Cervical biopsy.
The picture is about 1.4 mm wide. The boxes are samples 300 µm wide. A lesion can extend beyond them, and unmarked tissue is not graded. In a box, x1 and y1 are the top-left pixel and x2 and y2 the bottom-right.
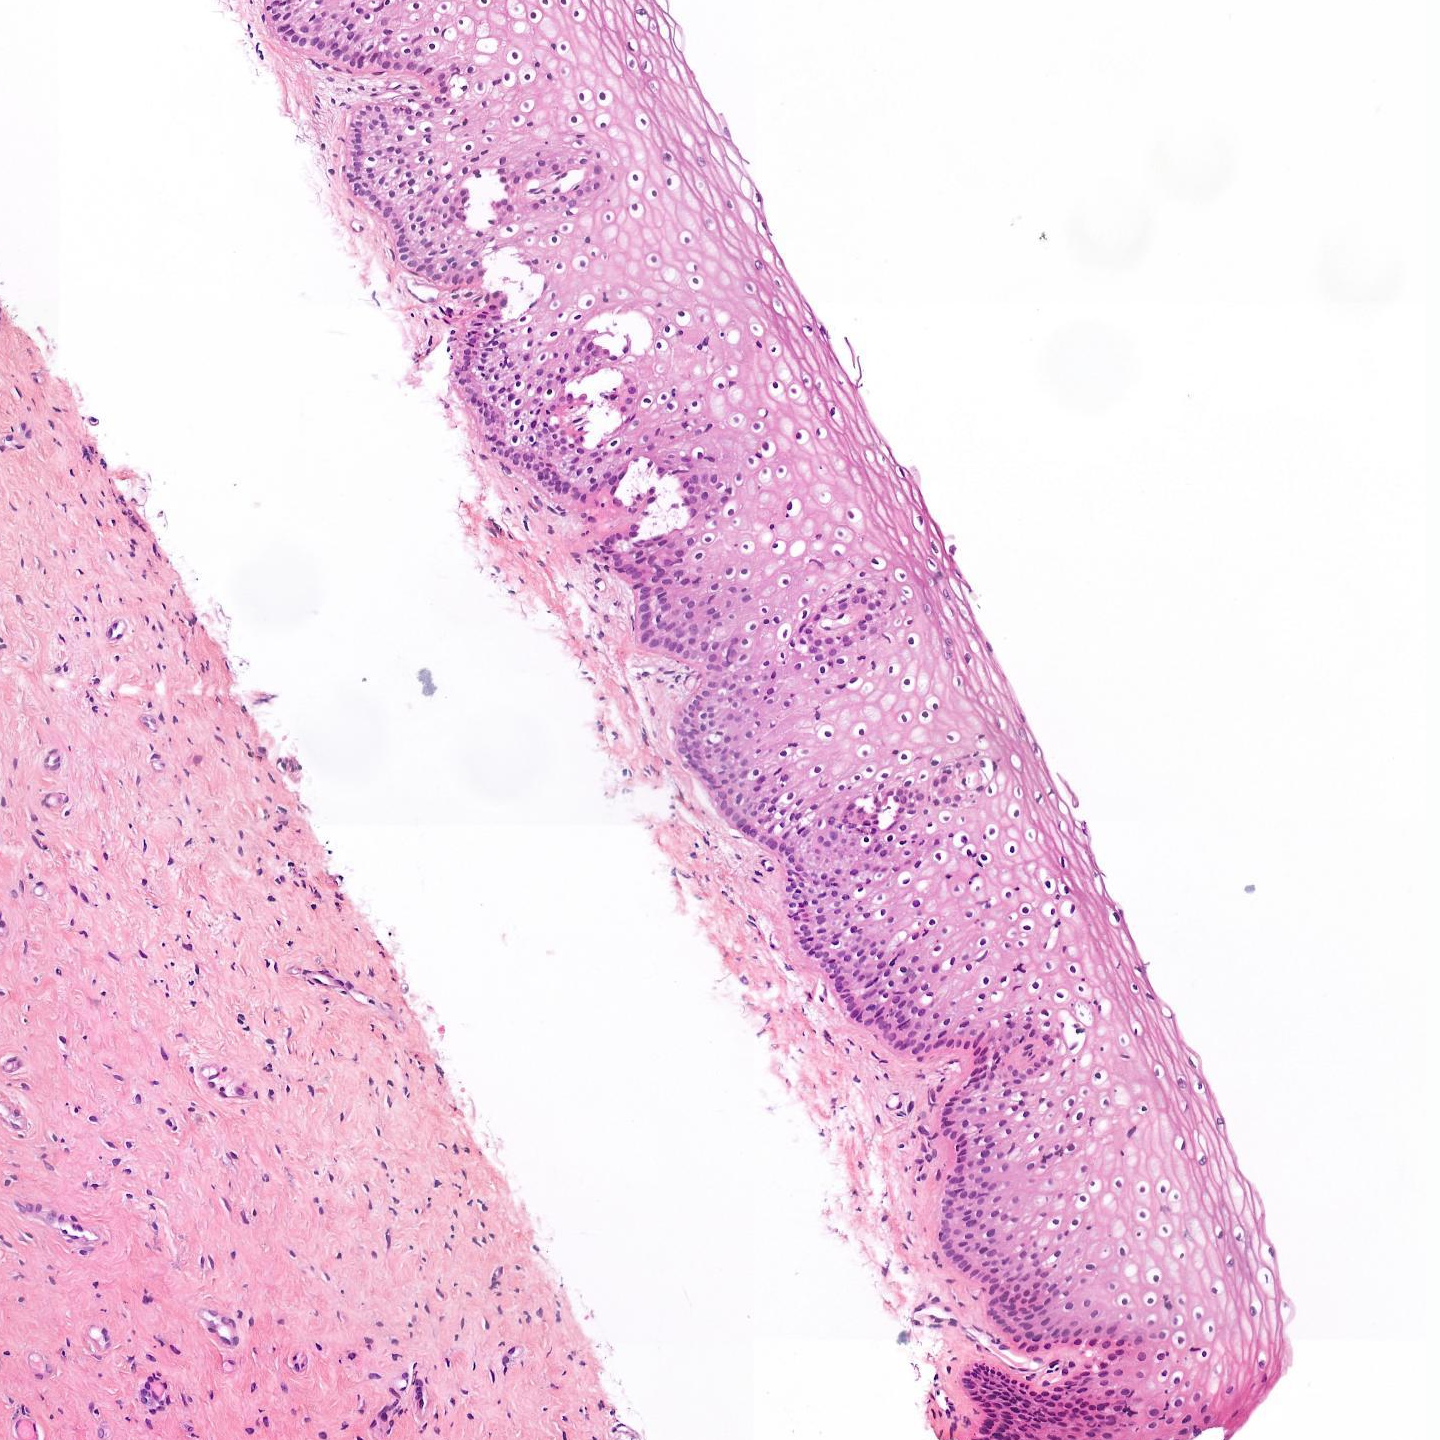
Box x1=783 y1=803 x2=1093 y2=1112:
Benign (normal or subnormal).